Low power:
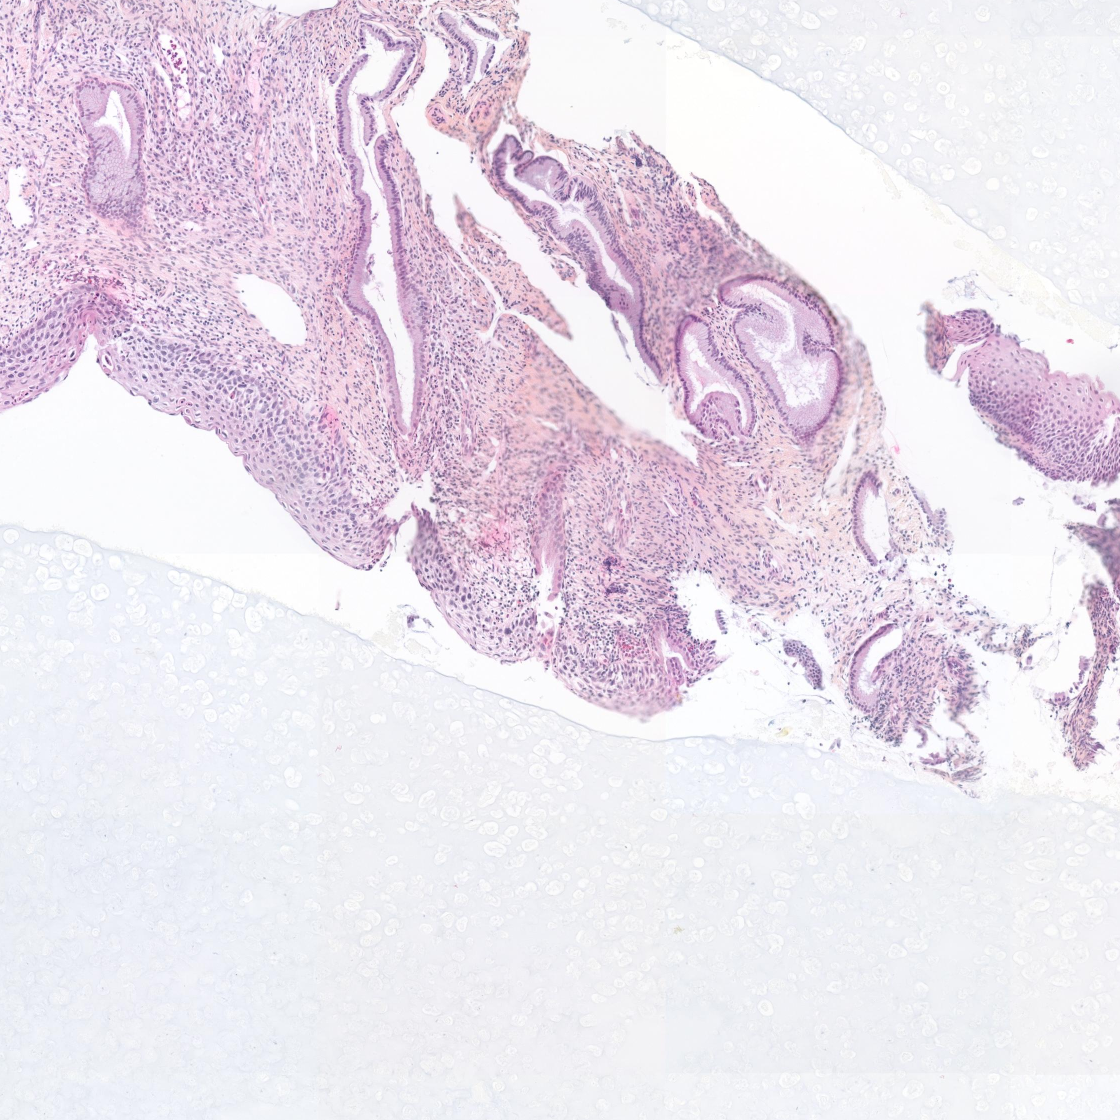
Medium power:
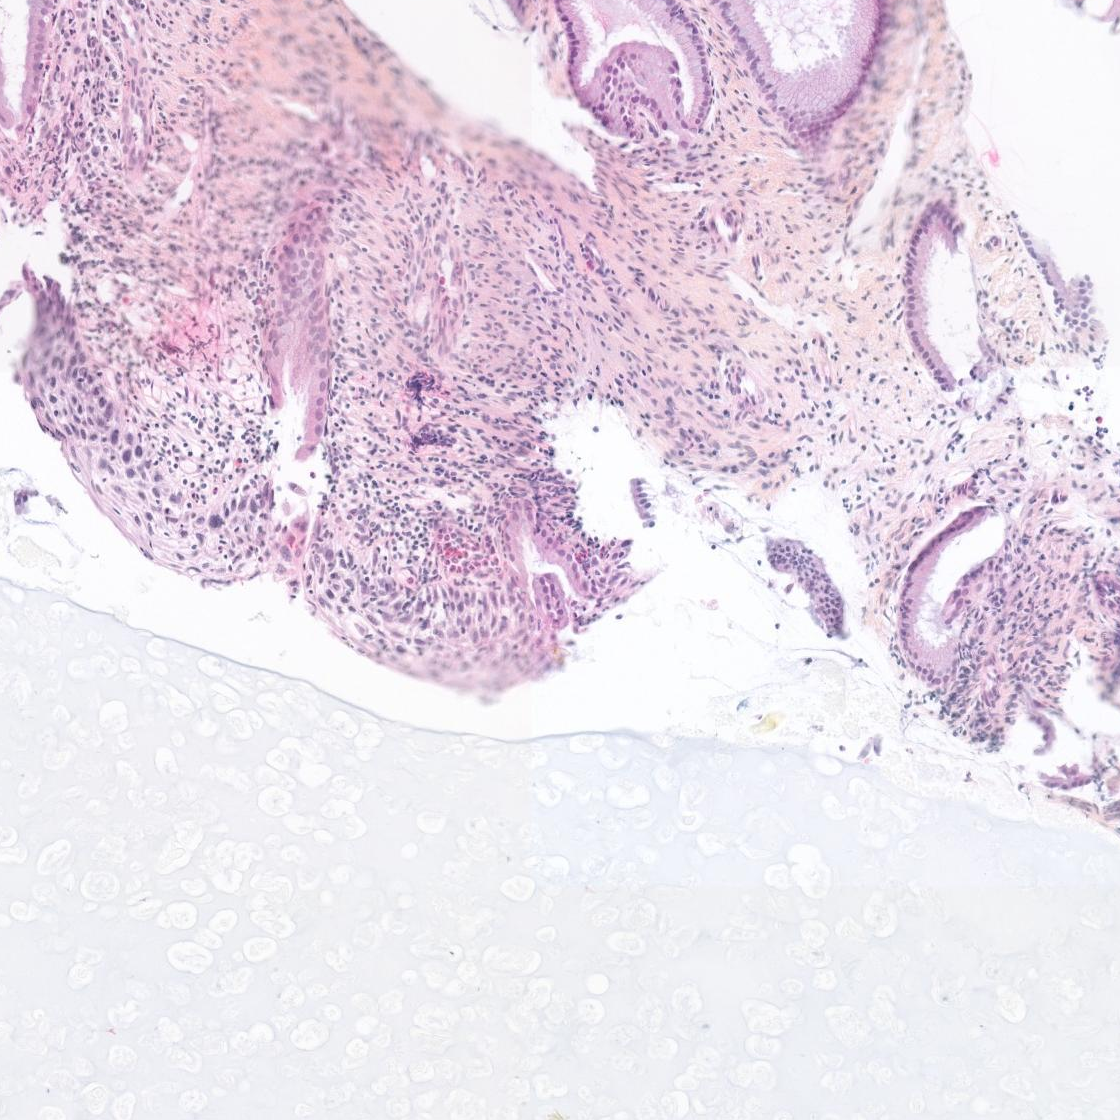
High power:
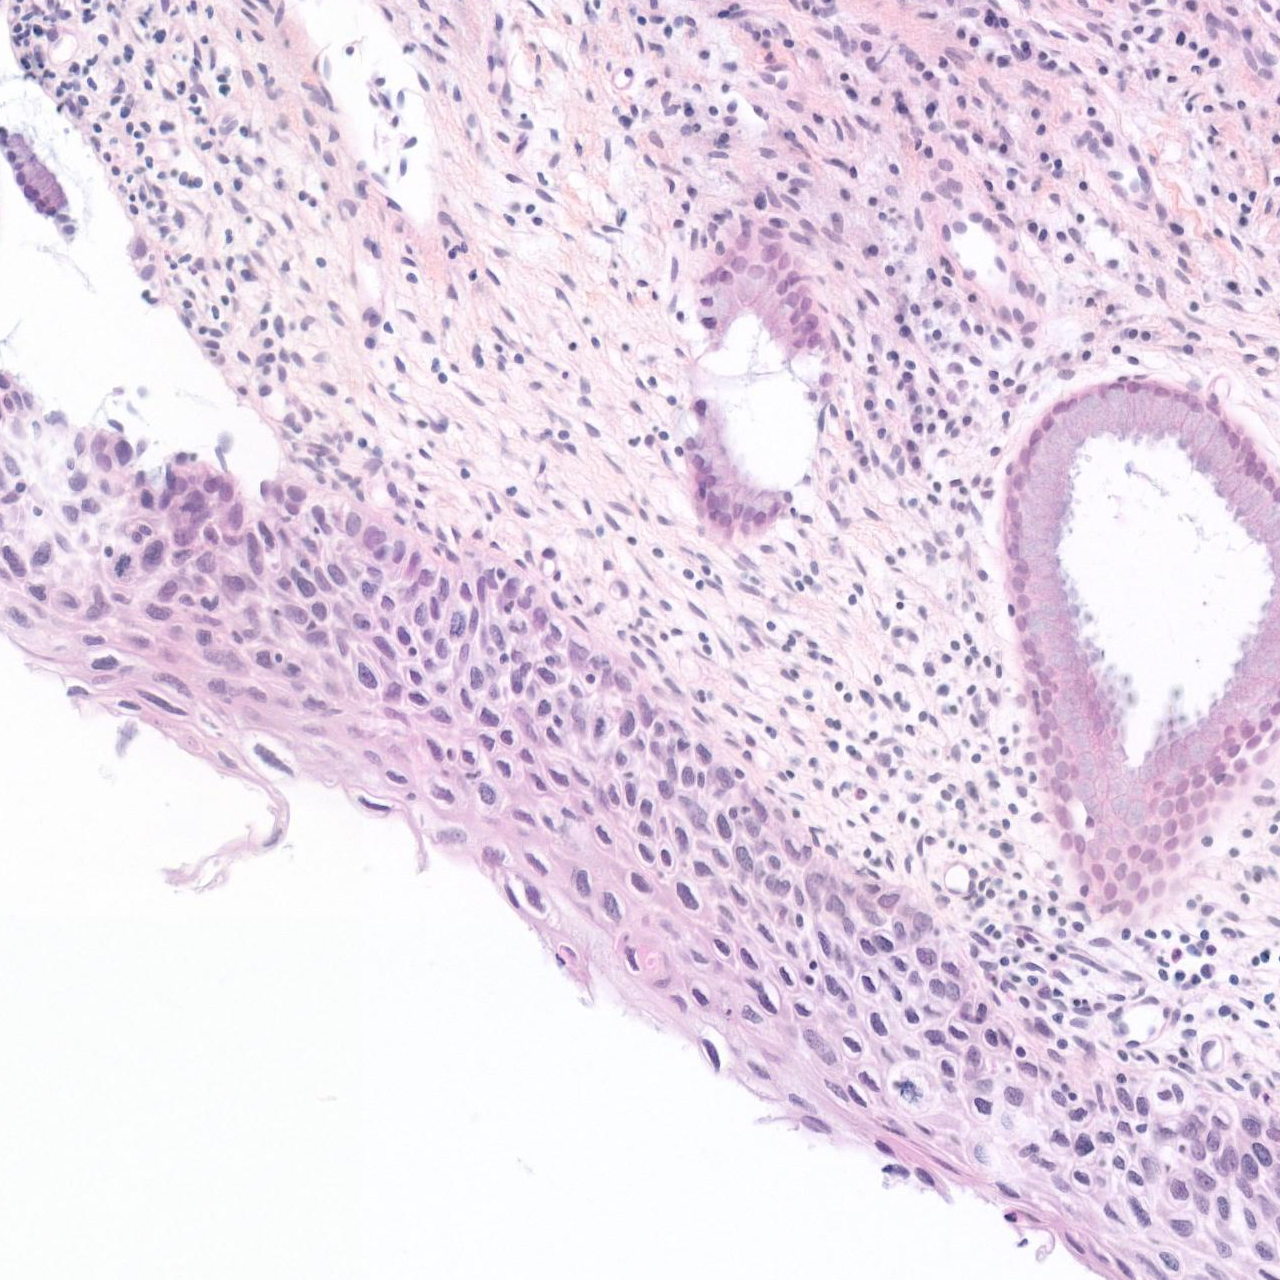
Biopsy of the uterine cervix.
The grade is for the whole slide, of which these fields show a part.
Slide grade: high-grade squamous intraepithelial lesion.